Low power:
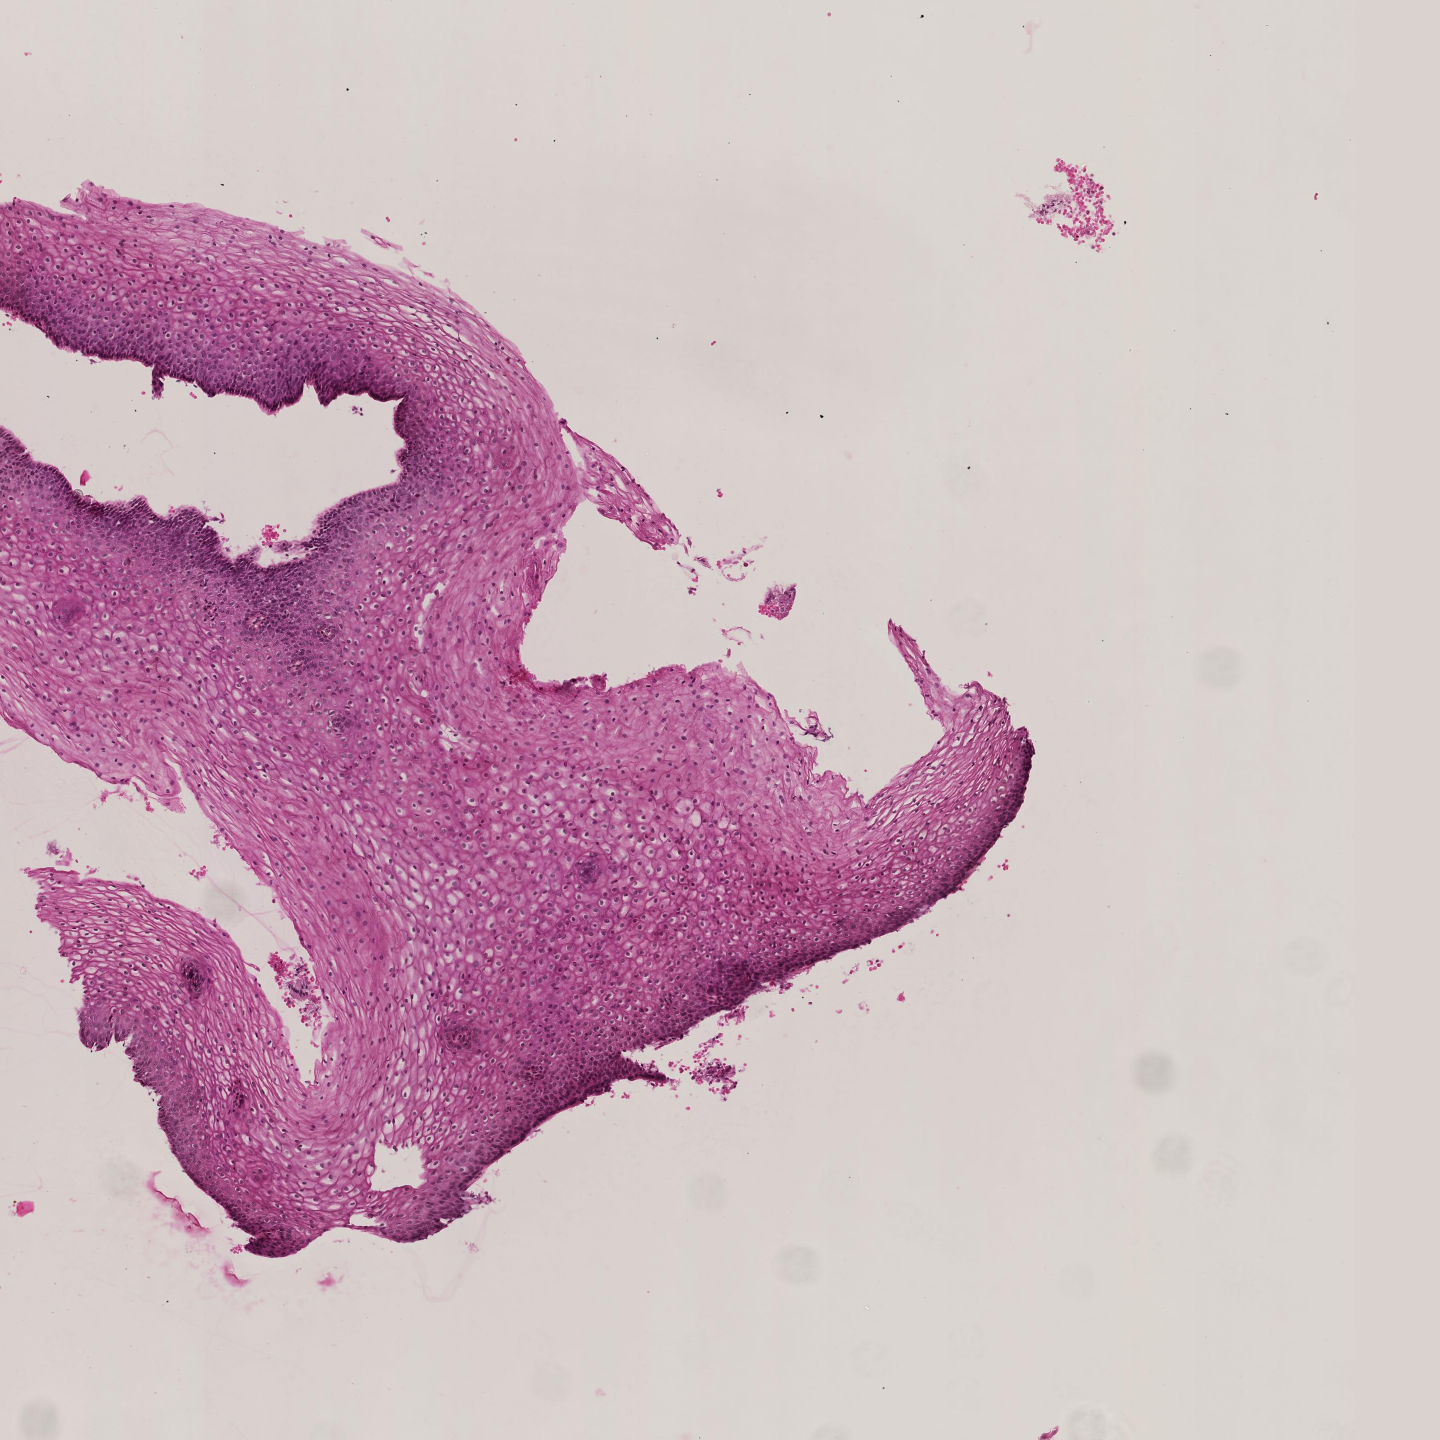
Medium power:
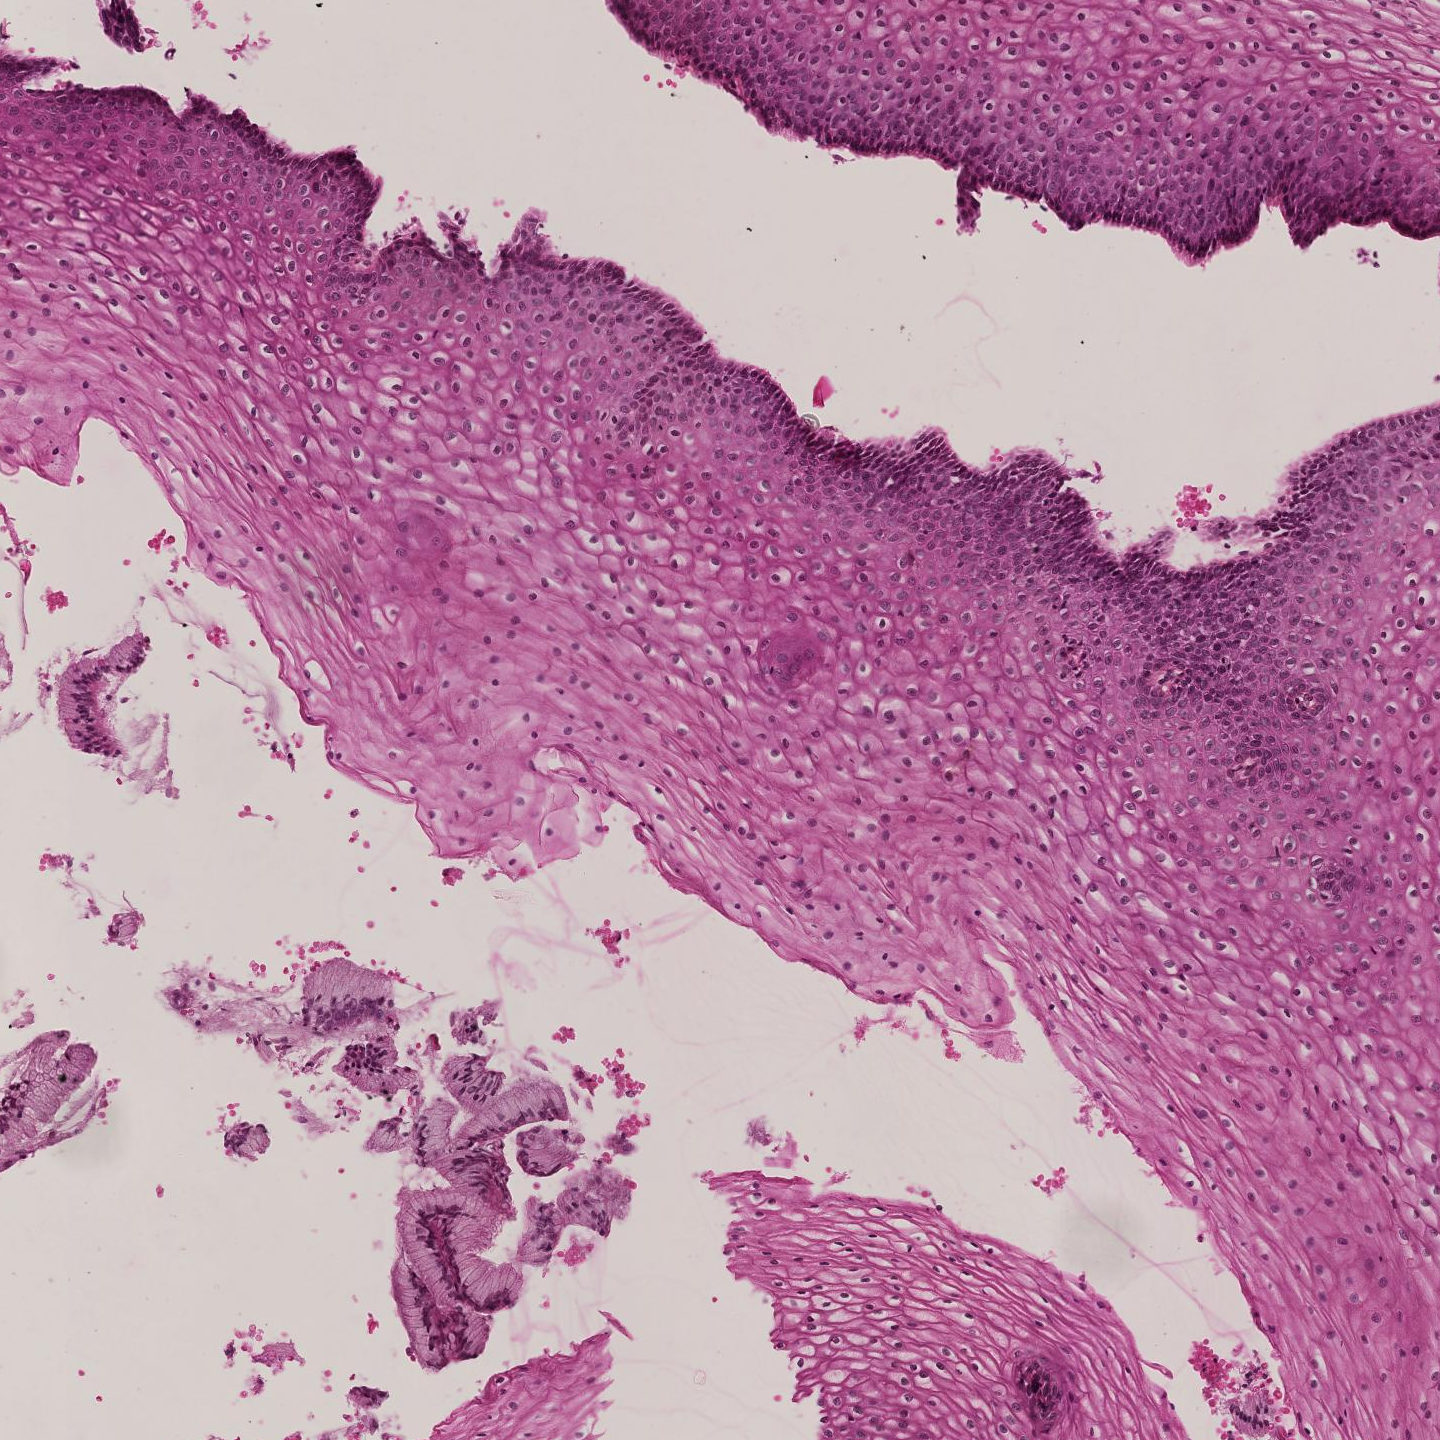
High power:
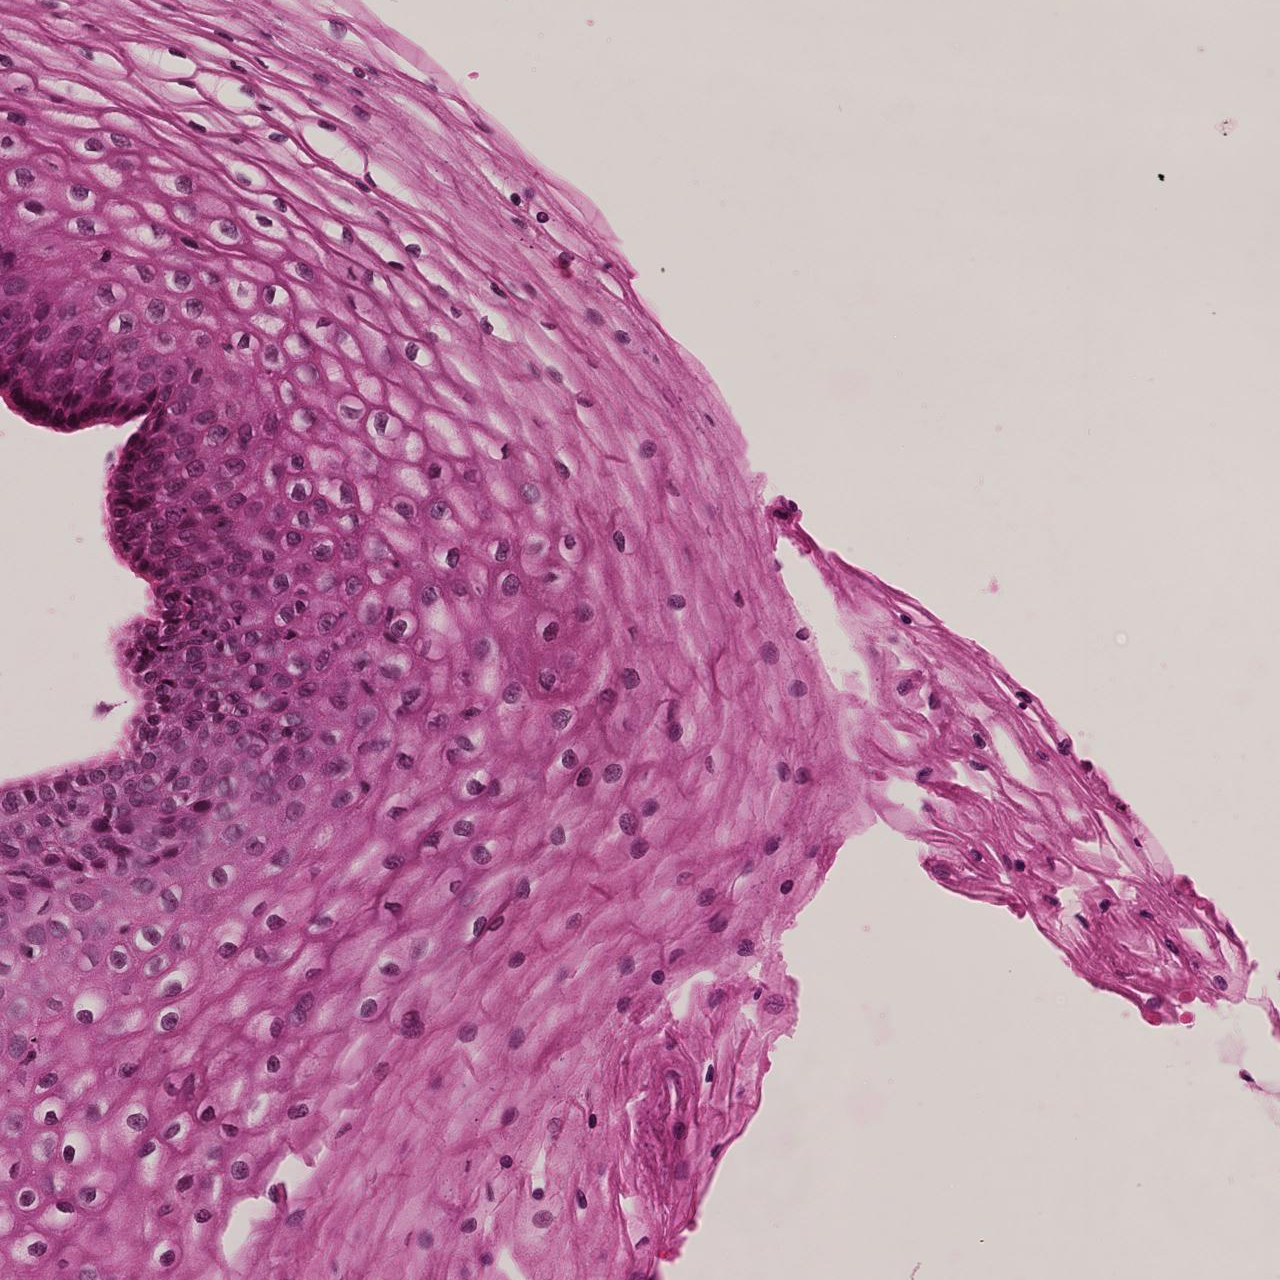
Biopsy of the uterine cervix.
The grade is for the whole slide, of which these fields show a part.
Most severe finding on the slide: benign.